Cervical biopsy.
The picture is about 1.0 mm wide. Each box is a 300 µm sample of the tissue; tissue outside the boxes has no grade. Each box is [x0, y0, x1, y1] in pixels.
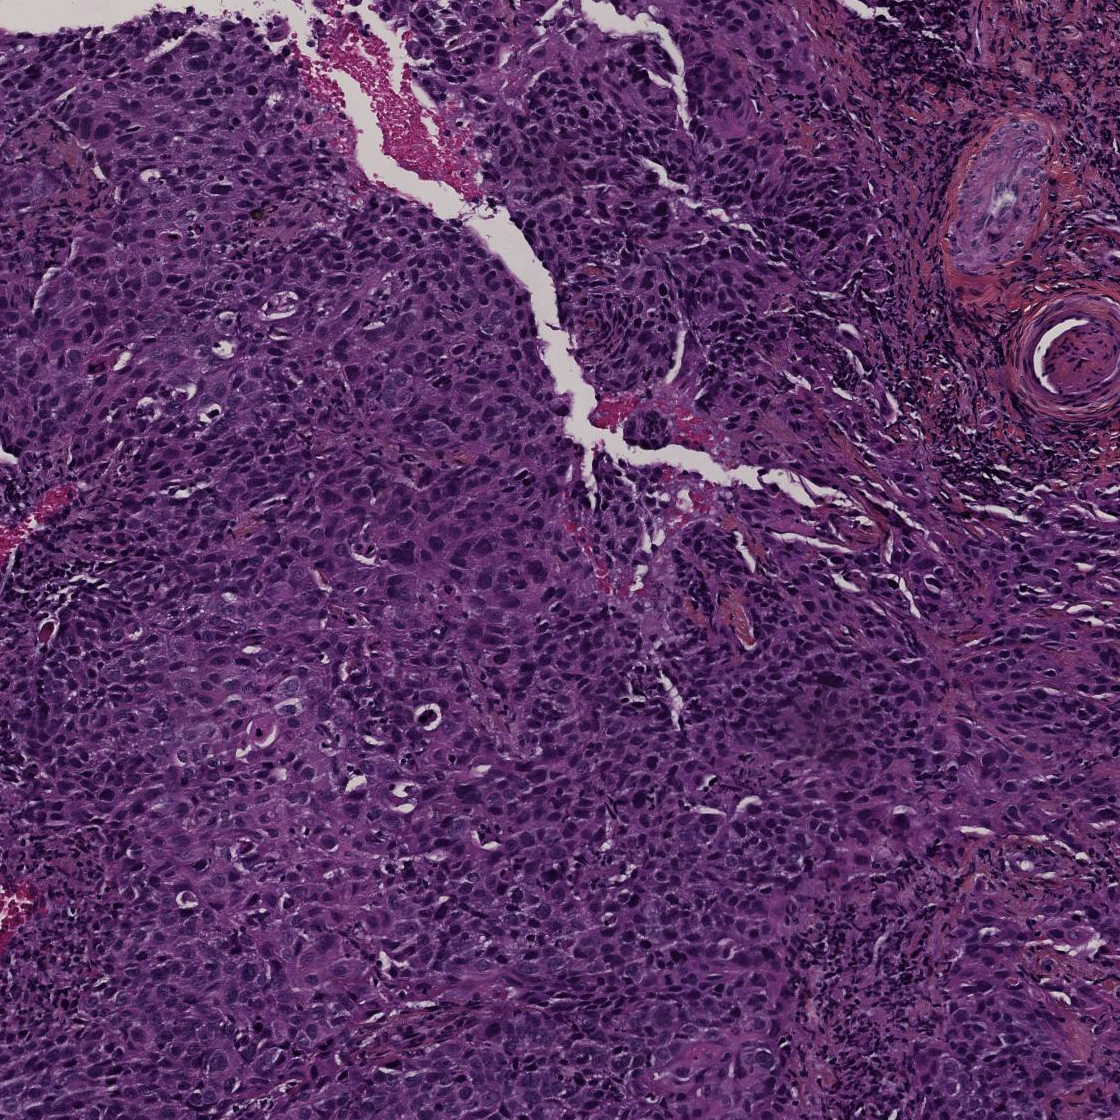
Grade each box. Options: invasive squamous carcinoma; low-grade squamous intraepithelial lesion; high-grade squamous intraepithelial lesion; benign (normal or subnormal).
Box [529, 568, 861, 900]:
Invasive squamous carcinoma.